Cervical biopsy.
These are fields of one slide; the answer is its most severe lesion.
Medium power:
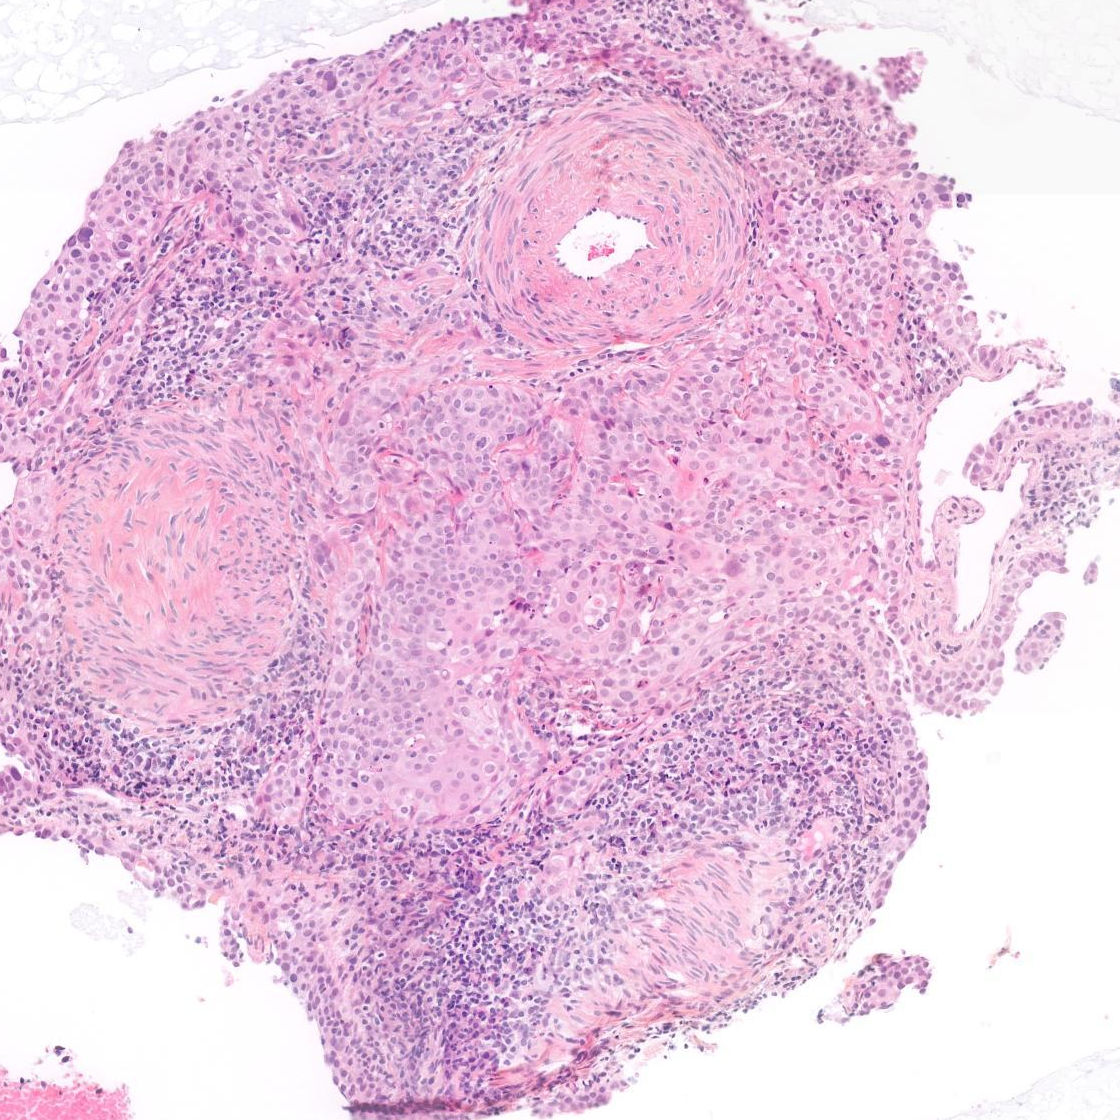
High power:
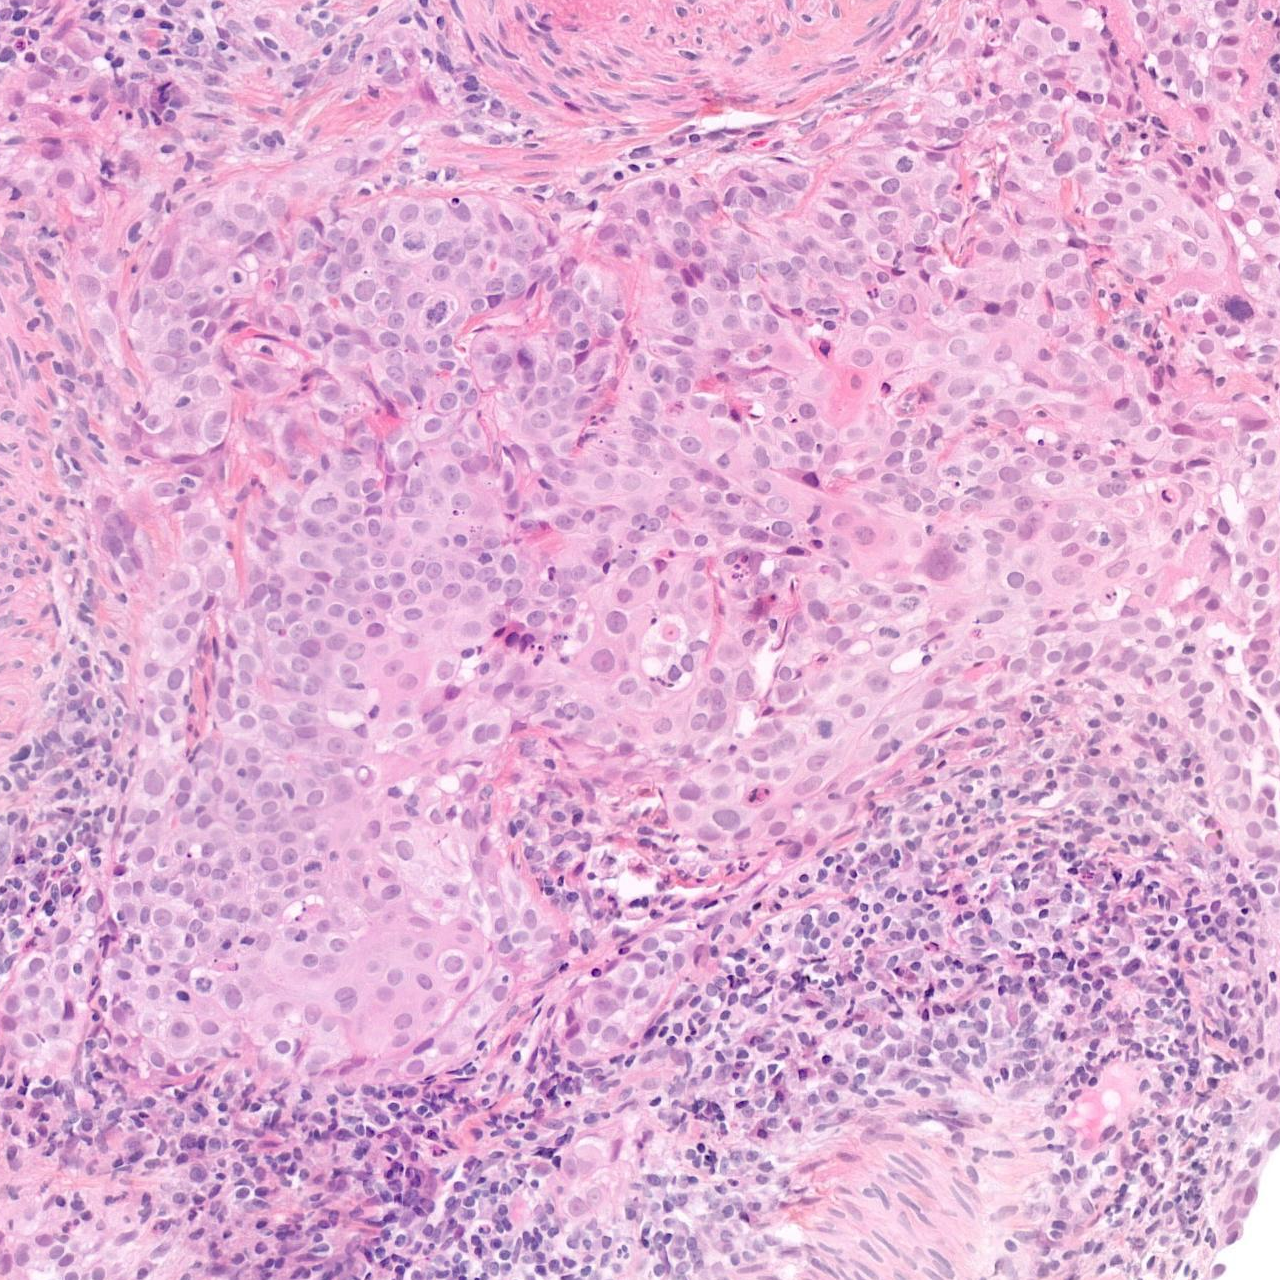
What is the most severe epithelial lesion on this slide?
Most severe finding on the slide: invasive squamous carcinoma.